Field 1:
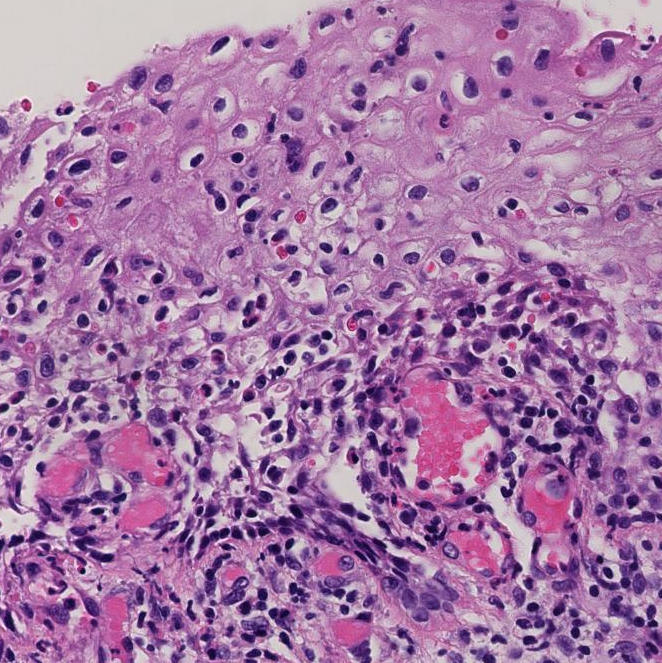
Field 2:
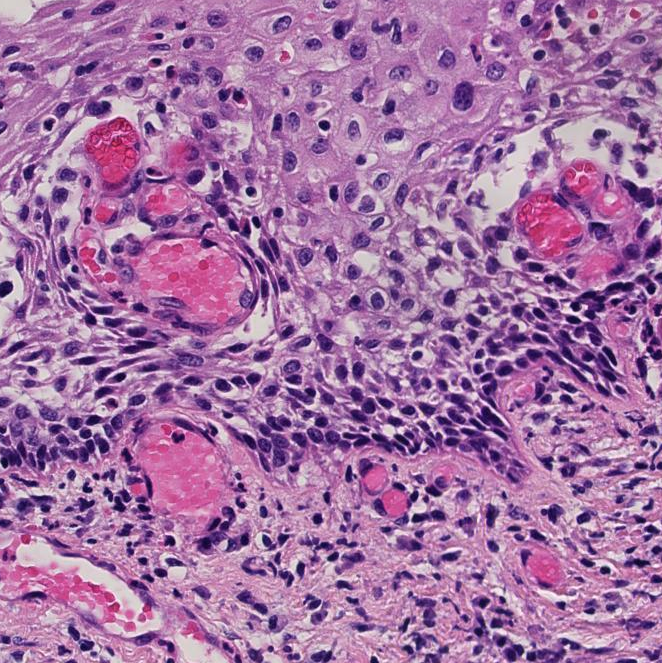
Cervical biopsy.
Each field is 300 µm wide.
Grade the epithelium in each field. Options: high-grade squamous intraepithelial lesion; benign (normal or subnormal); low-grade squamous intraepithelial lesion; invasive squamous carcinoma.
Field 1: low-grade squamous intraepithelial lesion.
Field 2: low-grade squamous intraepithelial lesion.